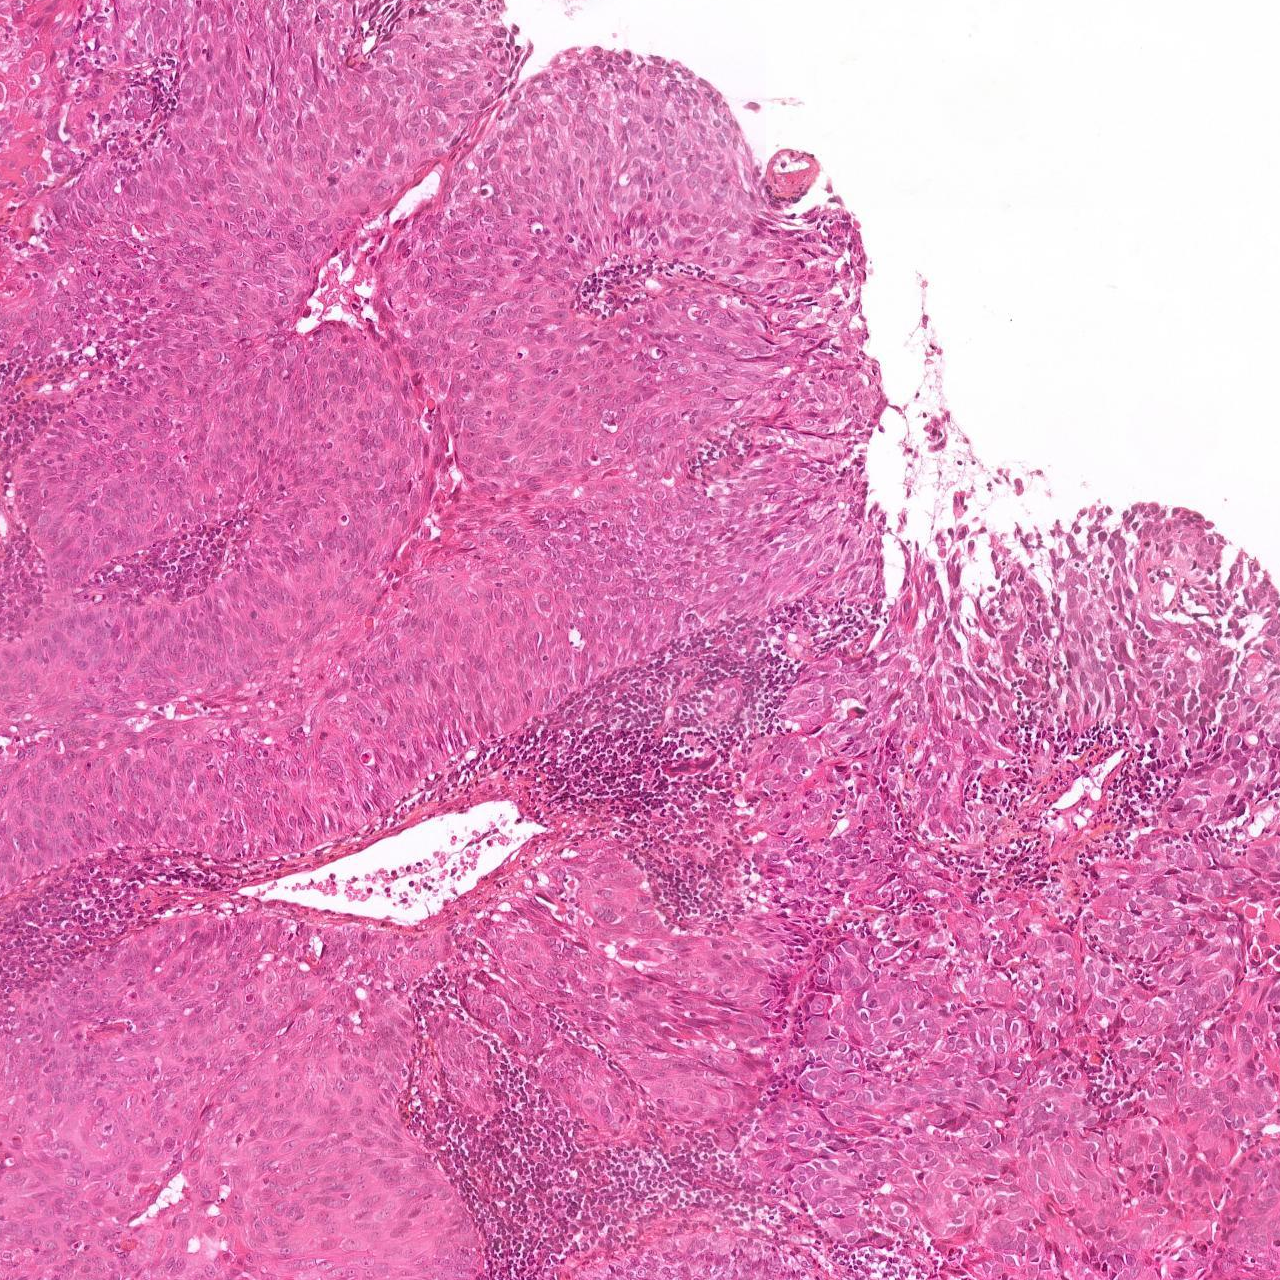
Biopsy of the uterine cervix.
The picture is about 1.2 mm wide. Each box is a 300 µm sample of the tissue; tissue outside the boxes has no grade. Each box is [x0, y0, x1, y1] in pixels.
Invasive cancer (squamous carcinoma): [598, 691, 907, 1001]